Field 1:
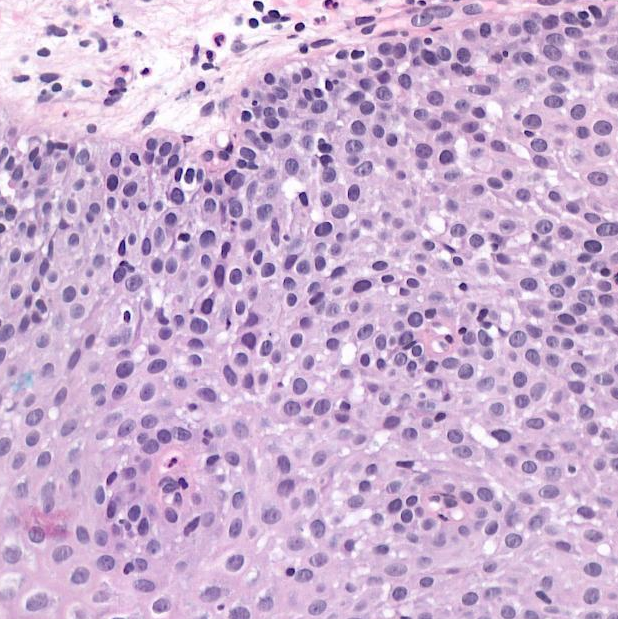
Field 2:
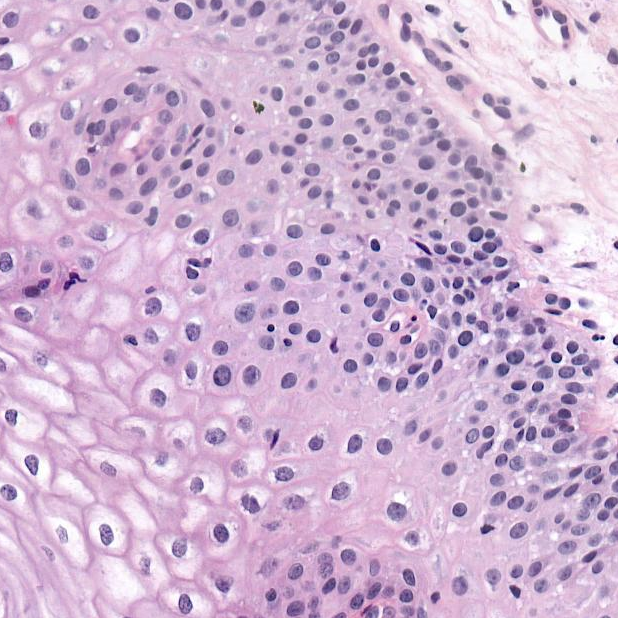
Biopsy of the uterine cervix.
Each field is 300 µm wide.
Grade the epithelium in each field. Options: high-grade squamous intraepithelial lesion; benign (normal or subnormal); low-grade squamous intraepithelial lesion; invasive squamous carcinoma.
Field 1: benign (normal or subnormal).
Field 2: benign (normal or subnormal).